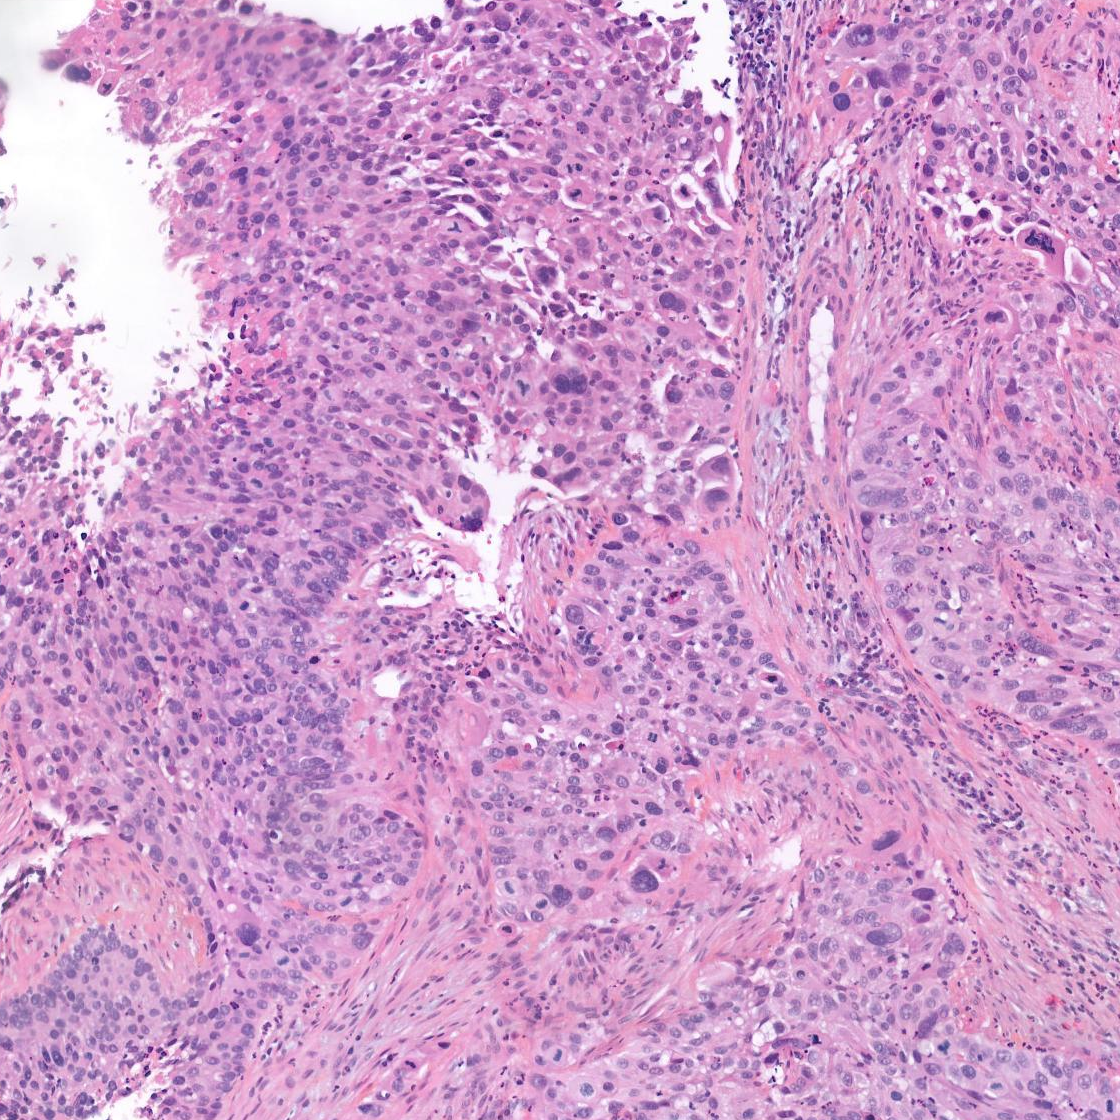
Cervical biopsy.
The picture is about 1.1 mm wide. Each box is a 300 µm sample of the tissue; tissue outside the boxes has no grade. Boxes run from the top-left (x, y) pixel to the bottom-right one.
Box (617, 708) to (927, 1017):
Invasive cancer (squamous carcinoma).